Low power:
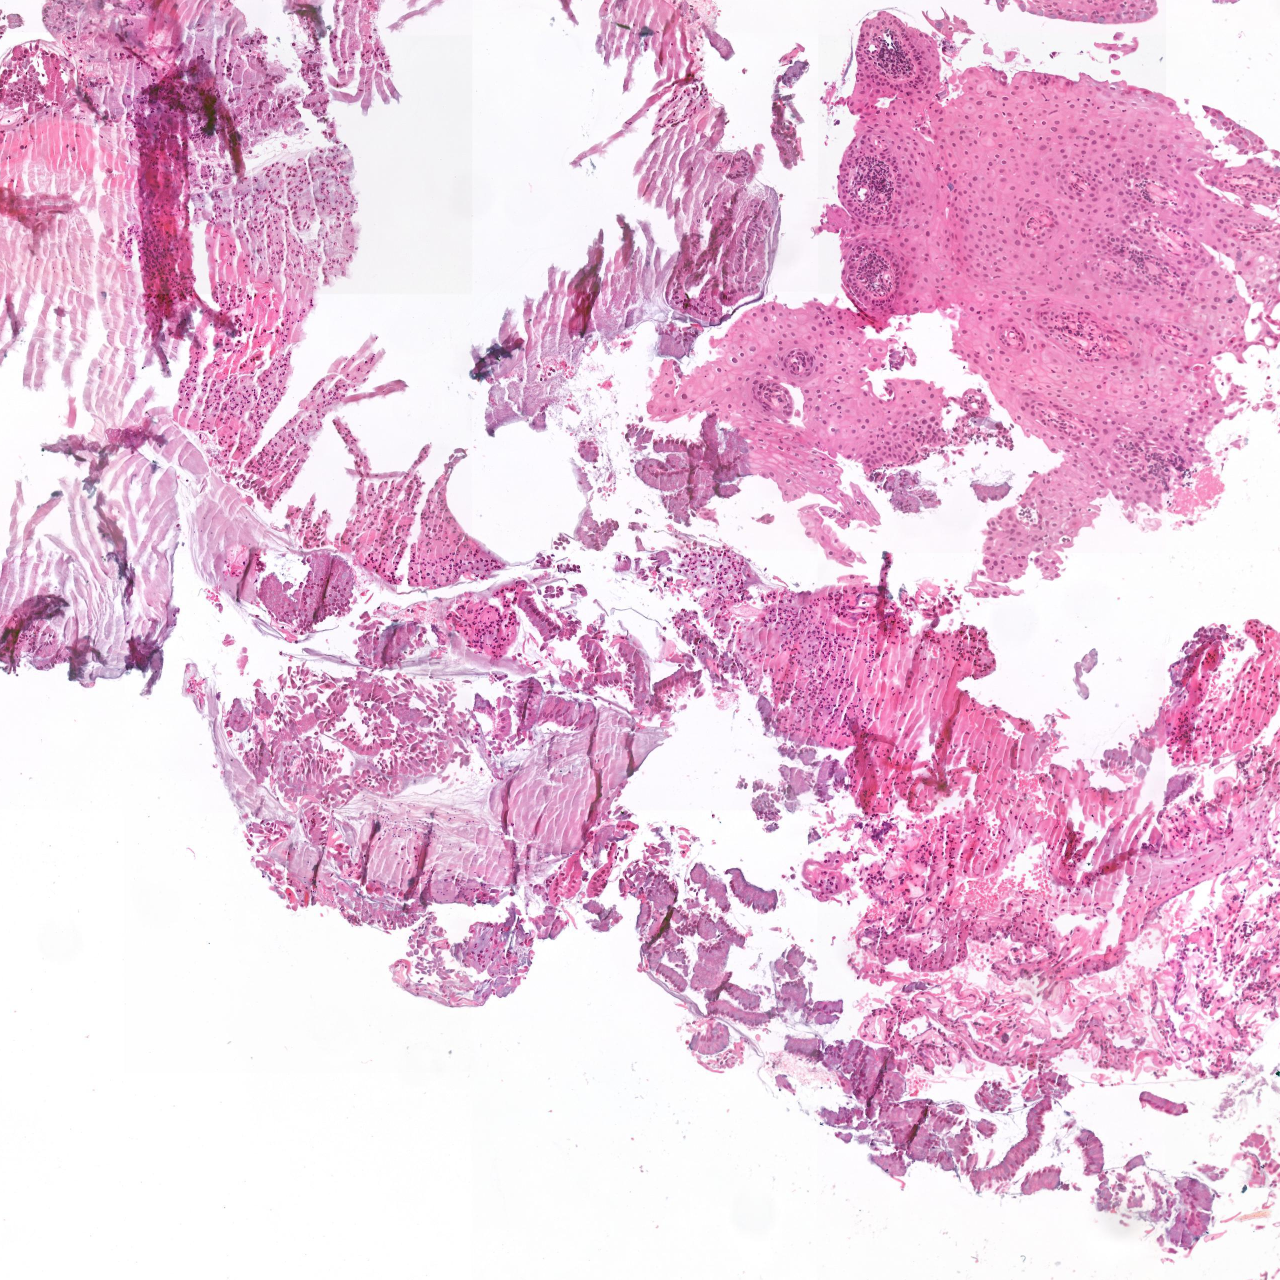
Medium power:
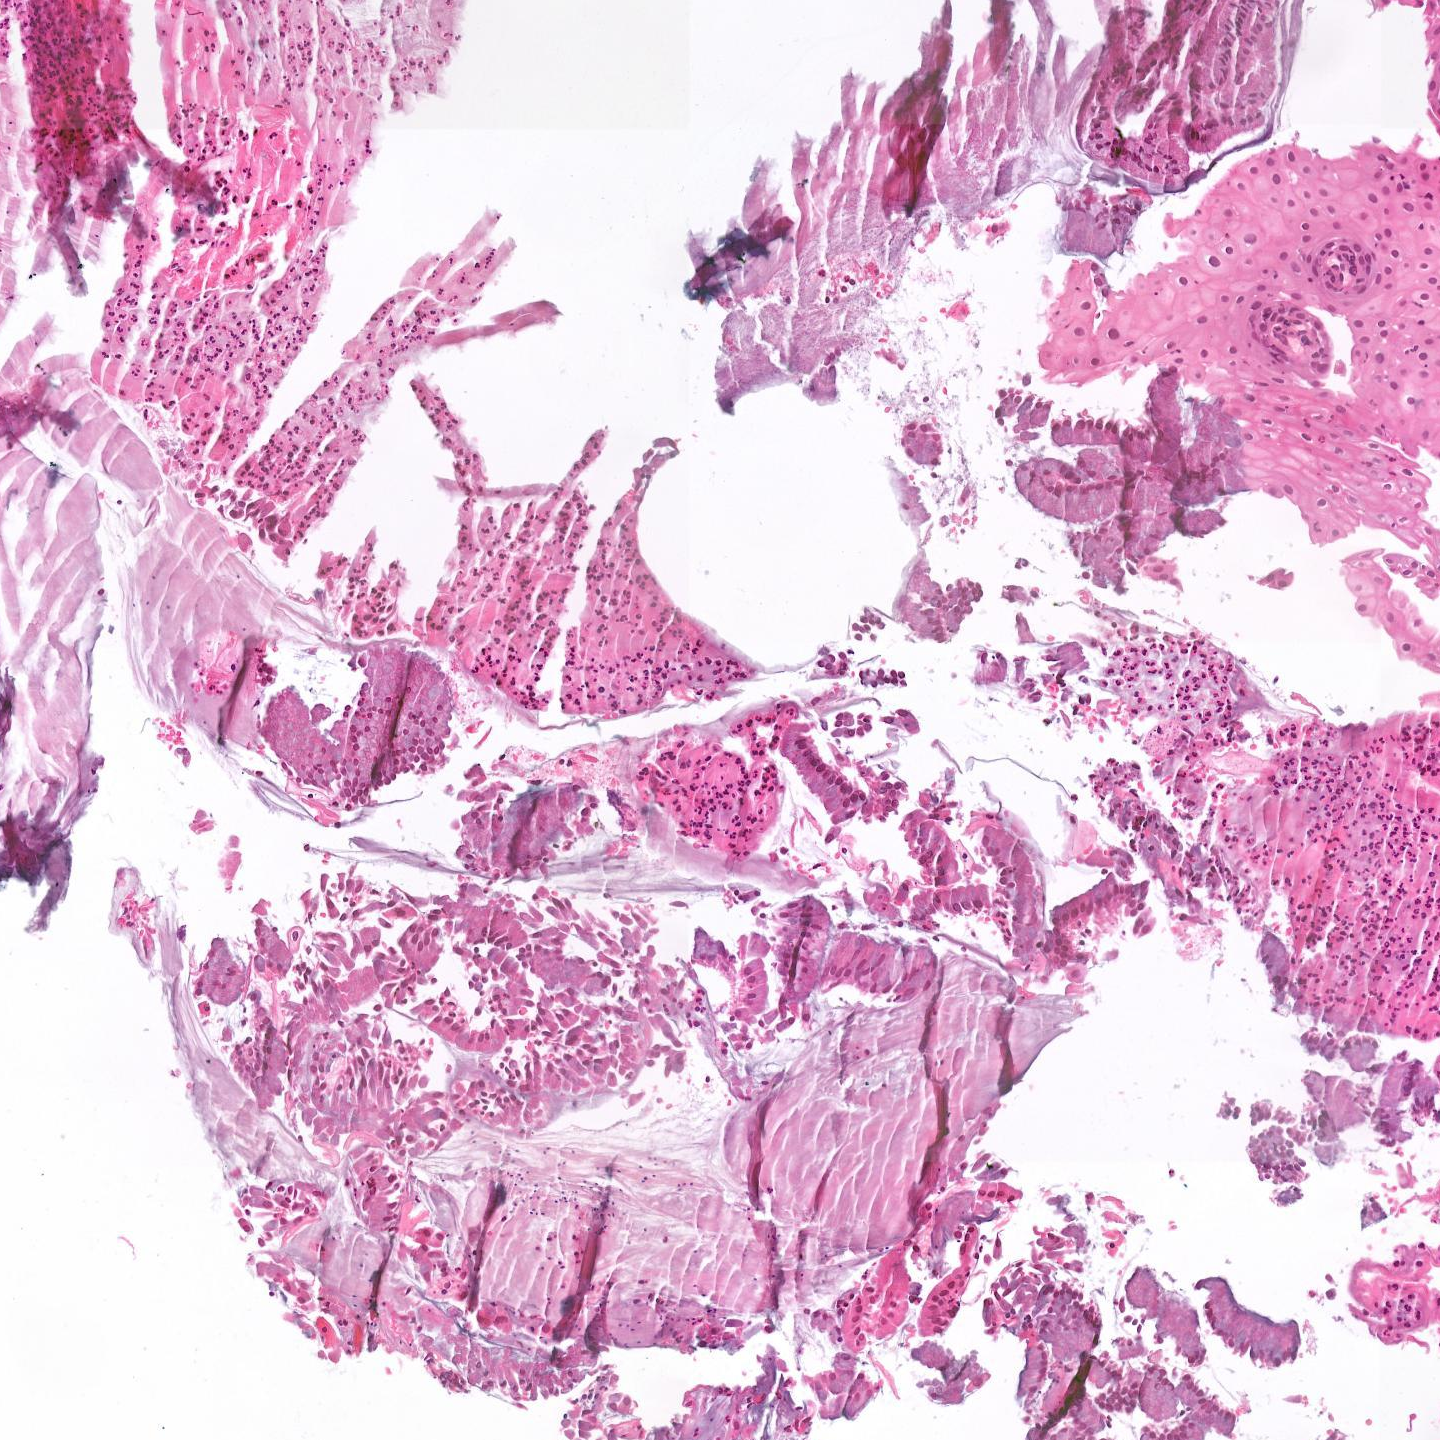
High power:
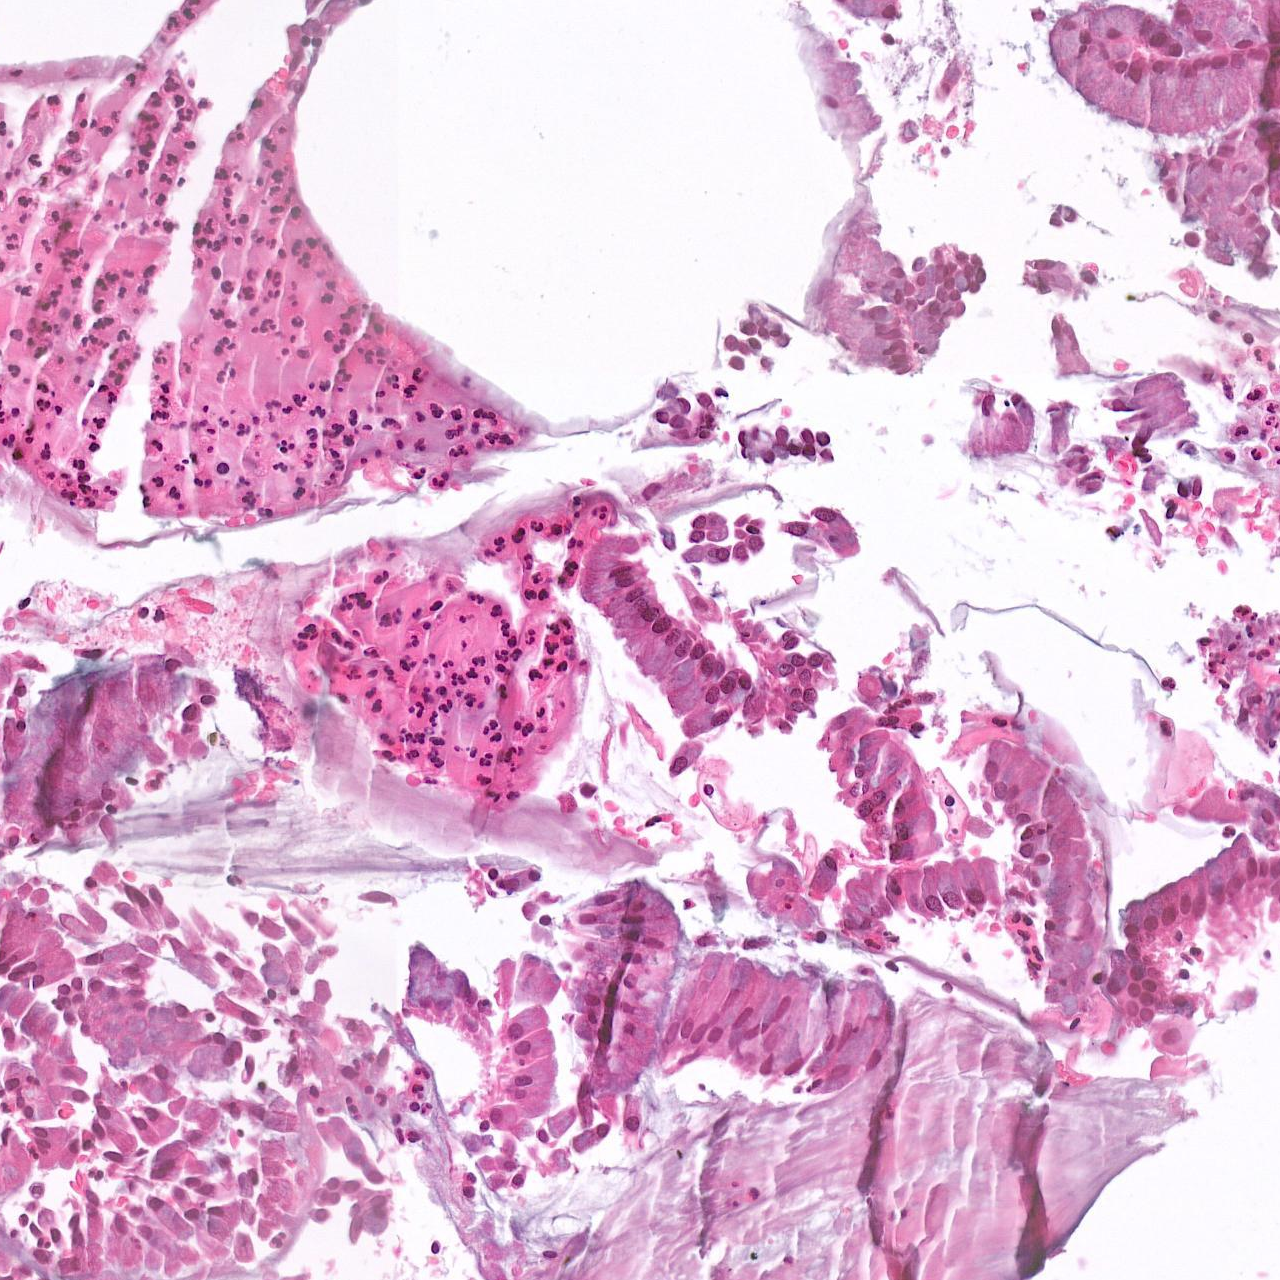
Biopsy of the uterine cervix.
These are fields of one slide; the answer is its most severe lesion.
Most severe finding on the slide: benign.